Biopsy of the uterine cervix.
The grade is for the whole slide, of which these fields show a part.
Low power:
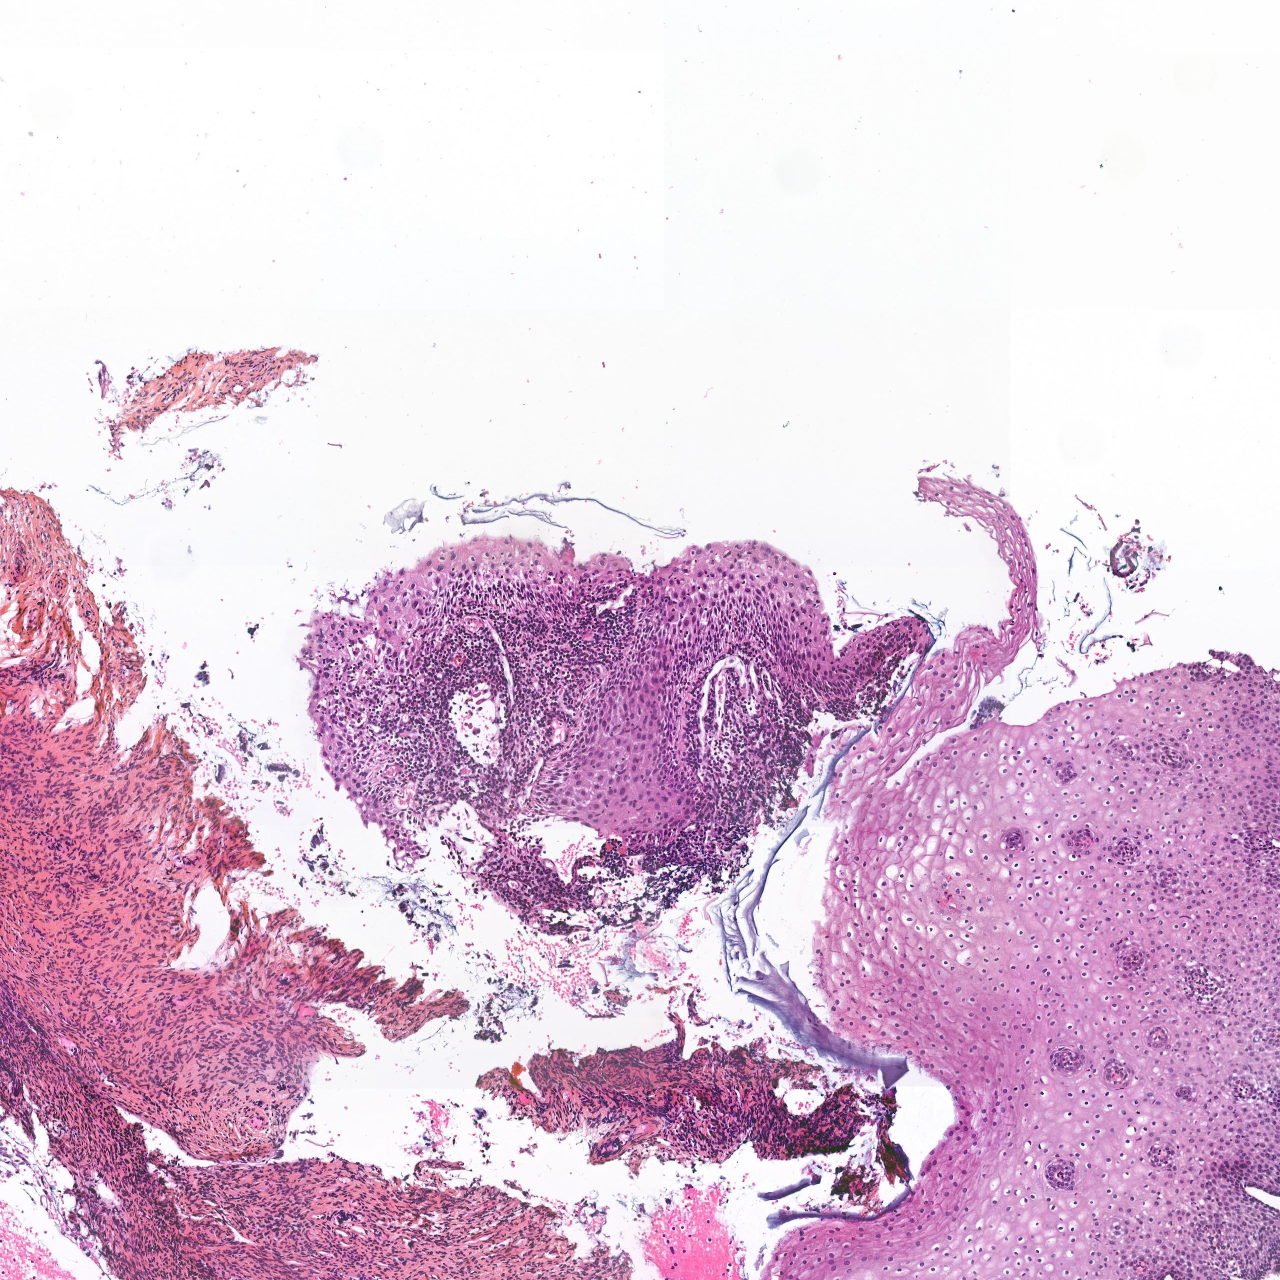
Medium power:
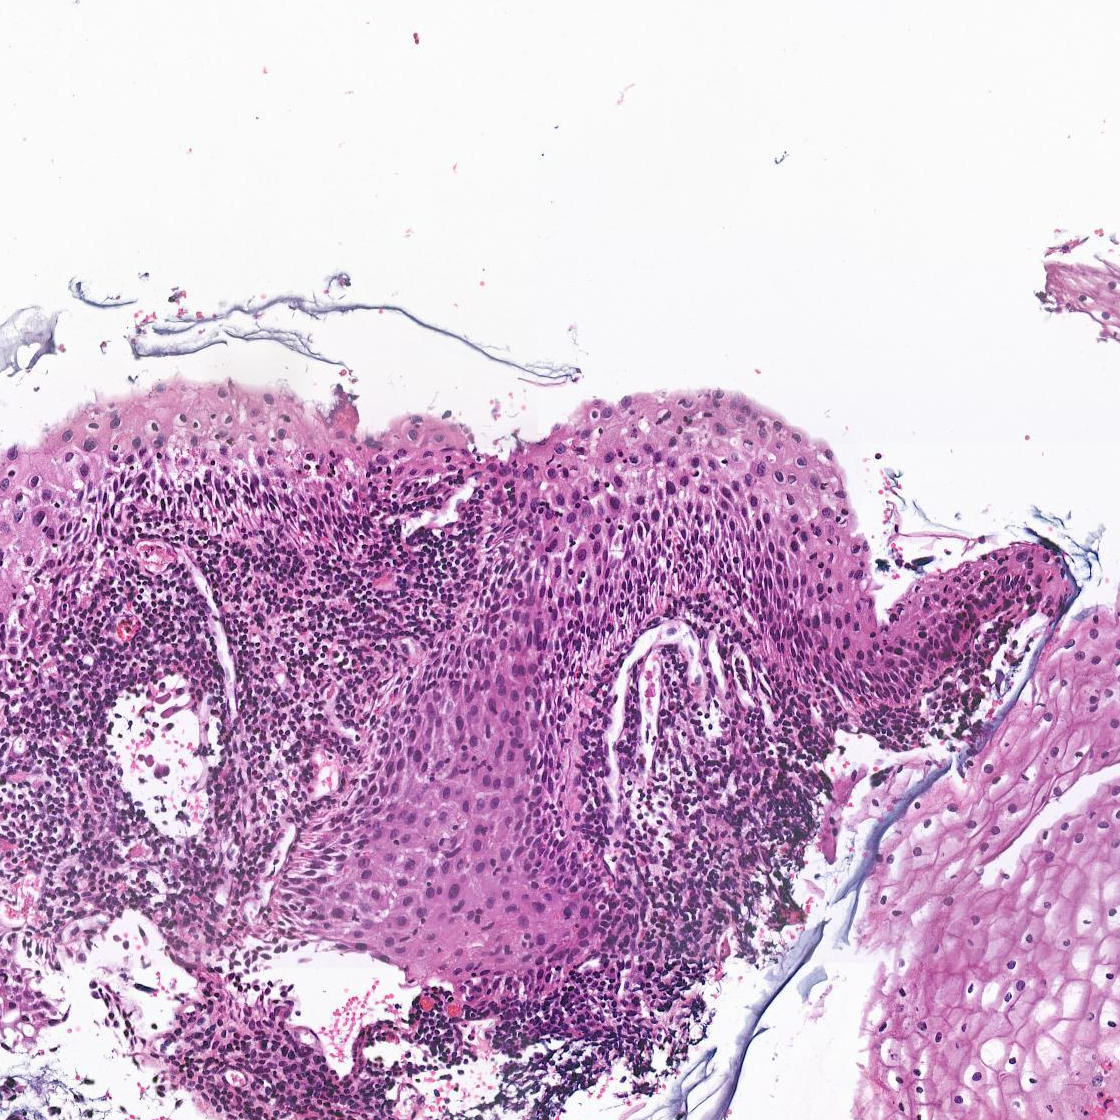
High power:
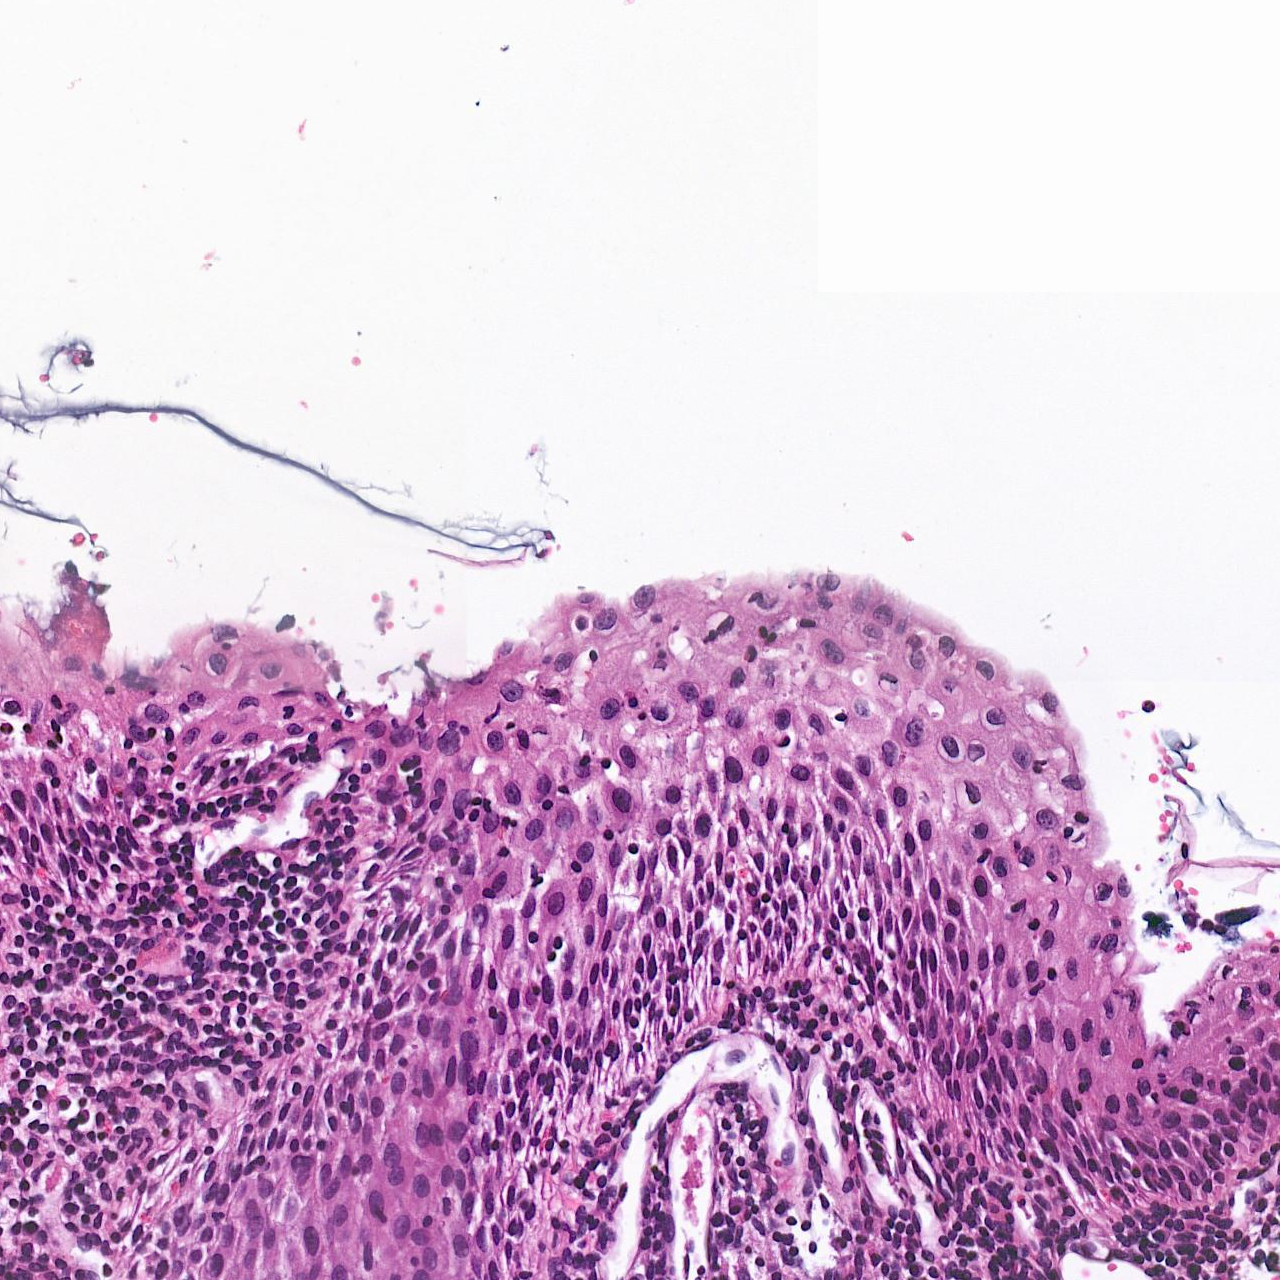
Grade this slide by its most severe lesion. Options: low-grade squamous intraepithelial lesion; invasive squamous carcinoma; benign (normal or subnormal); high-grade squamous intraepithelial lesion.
Low-grade squamous intraepithelial lesion.